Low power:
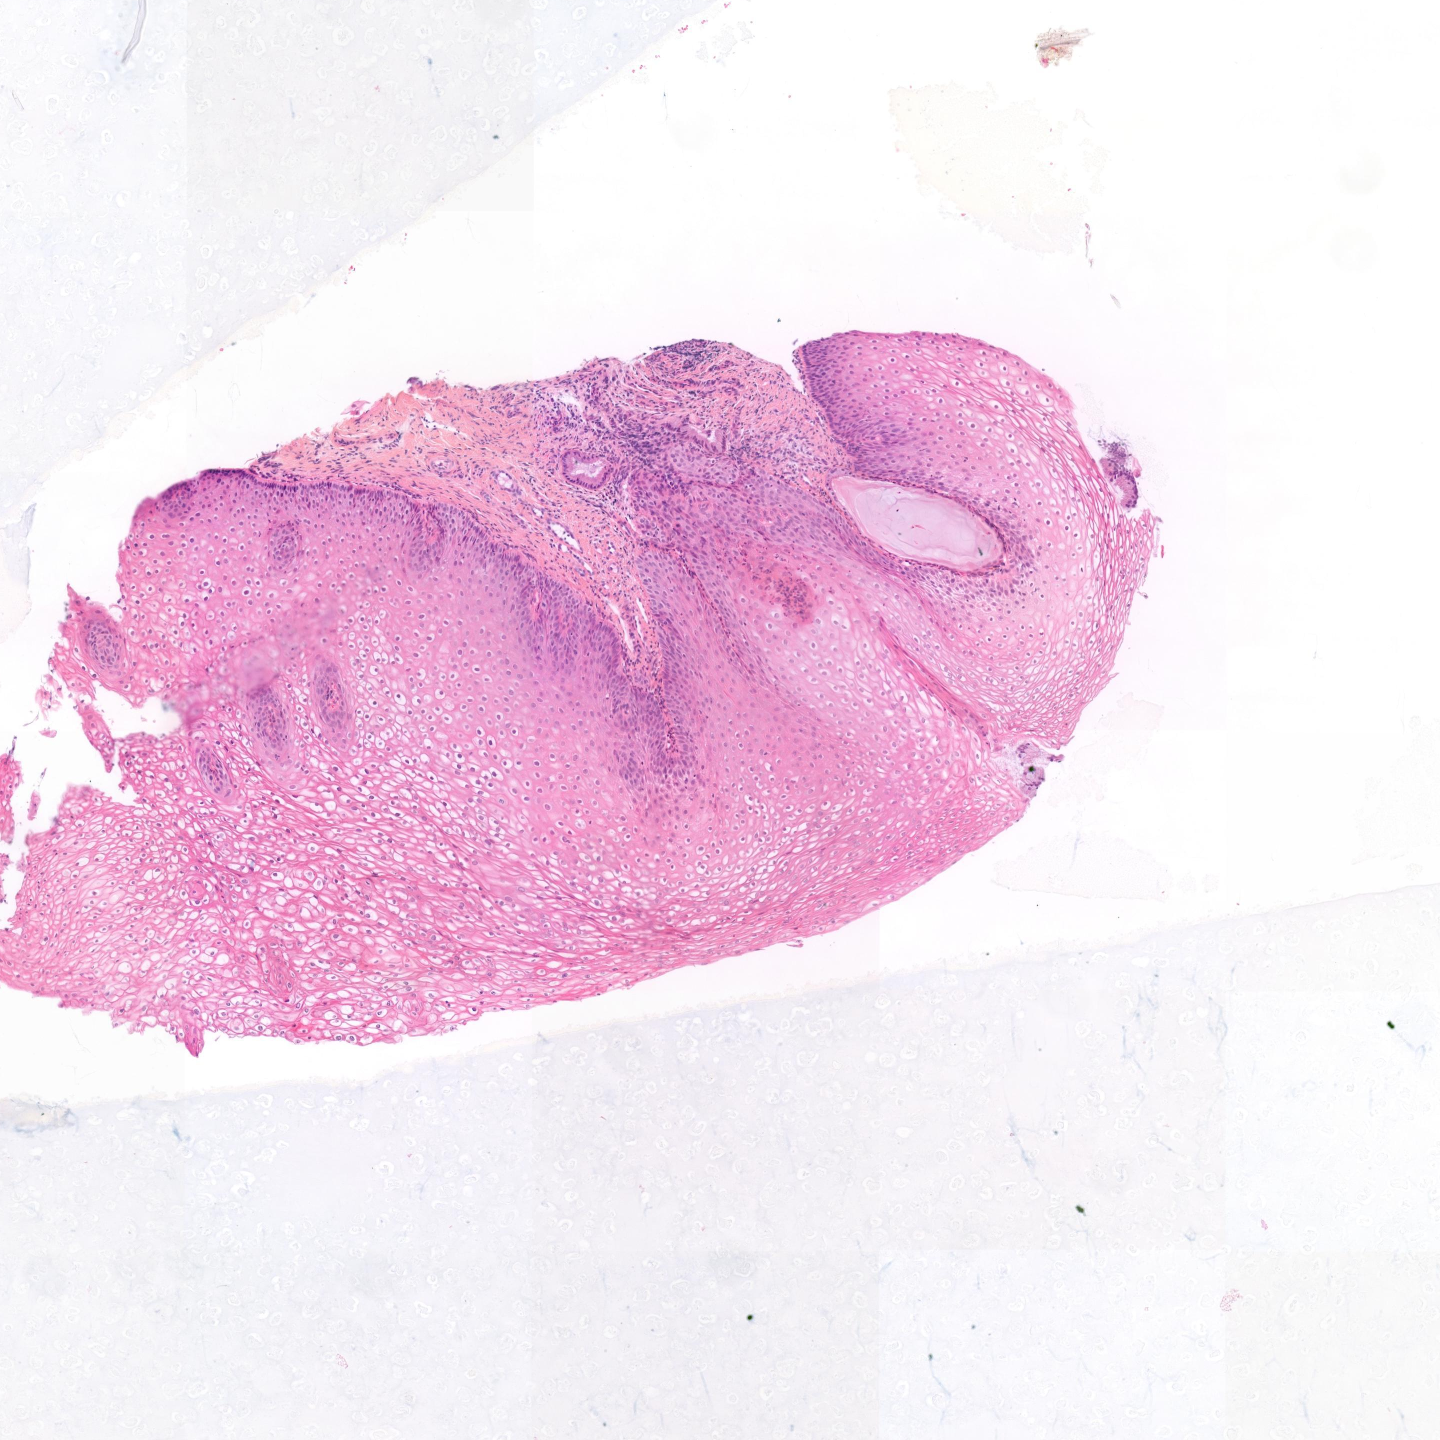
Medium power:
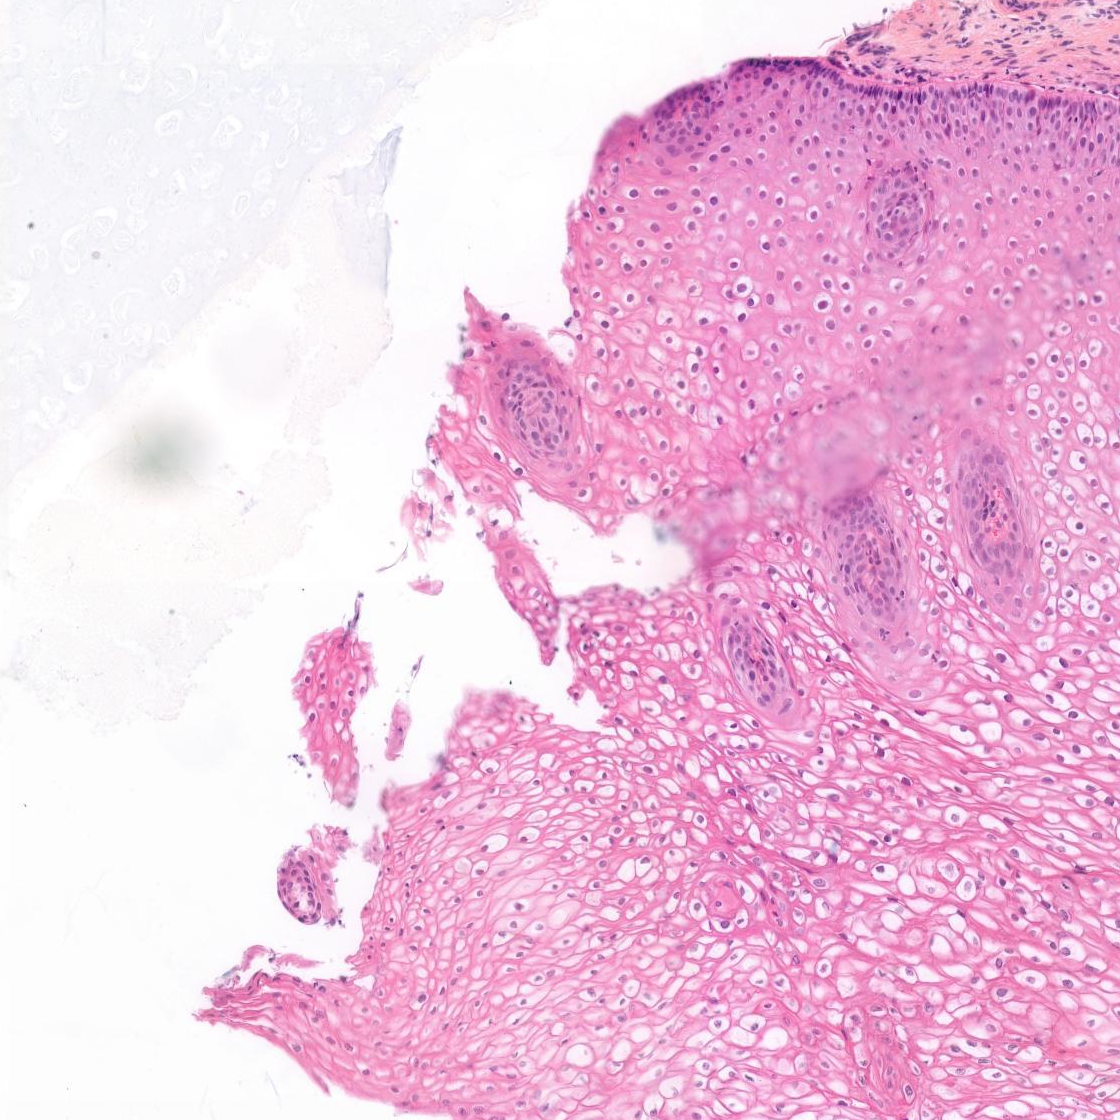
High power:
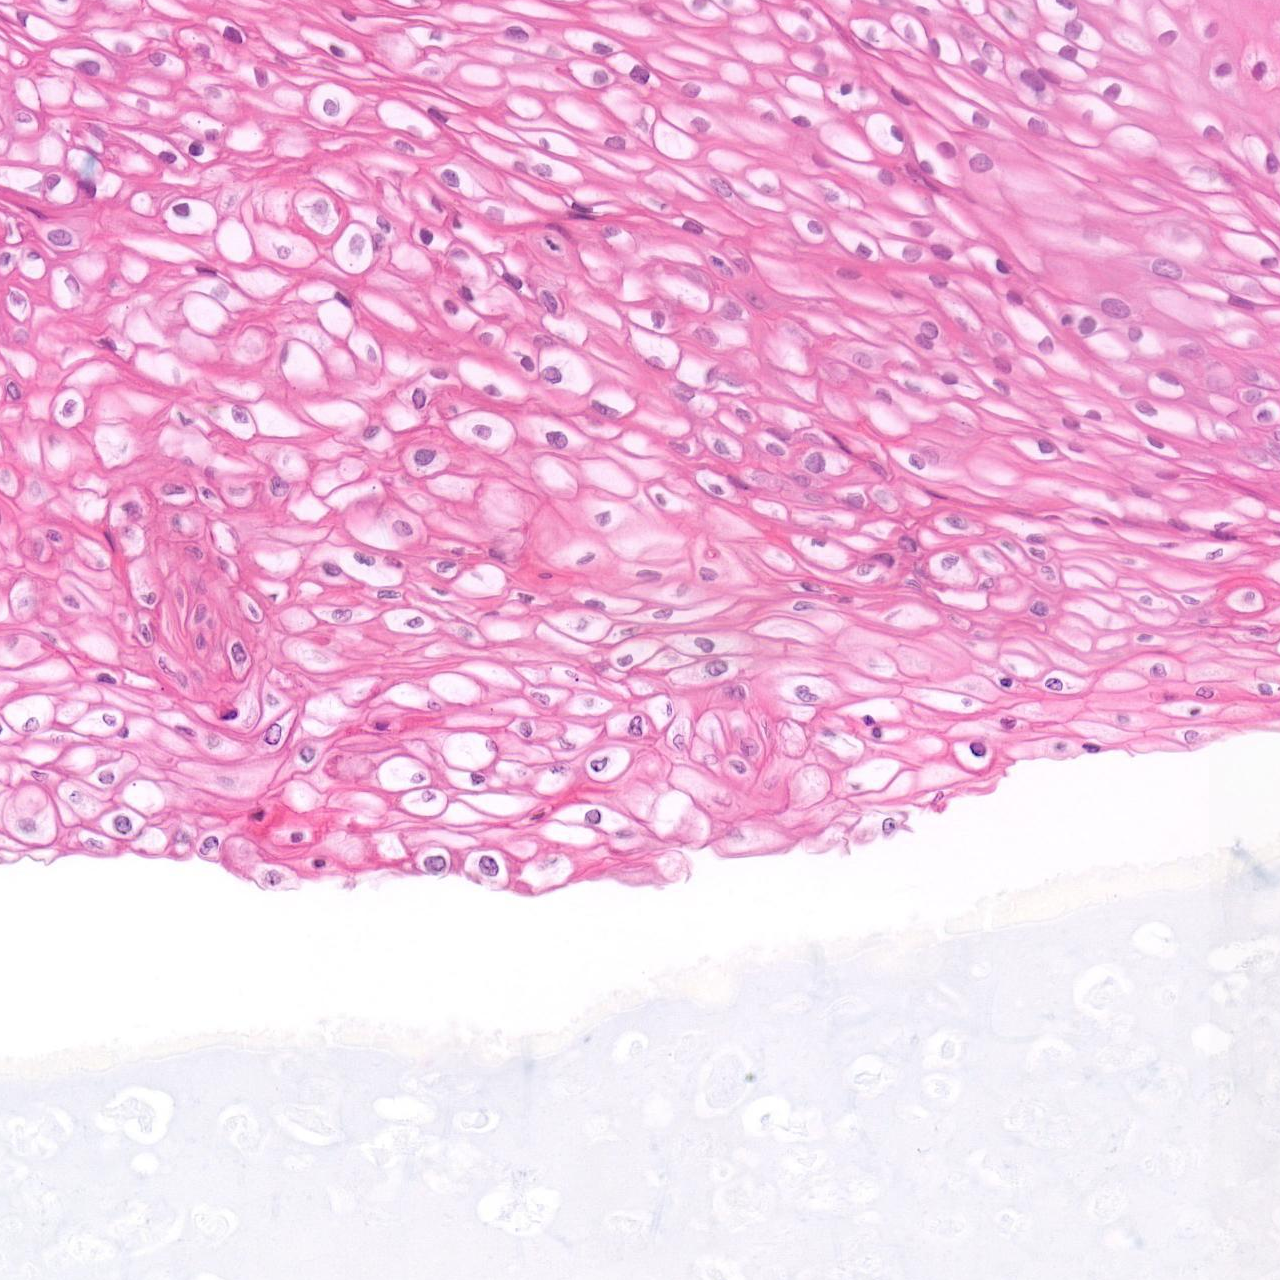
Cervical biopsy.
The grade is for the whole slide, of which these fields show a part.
Most severe finding on the slide: low-grade squamous intraepithelial lesion.